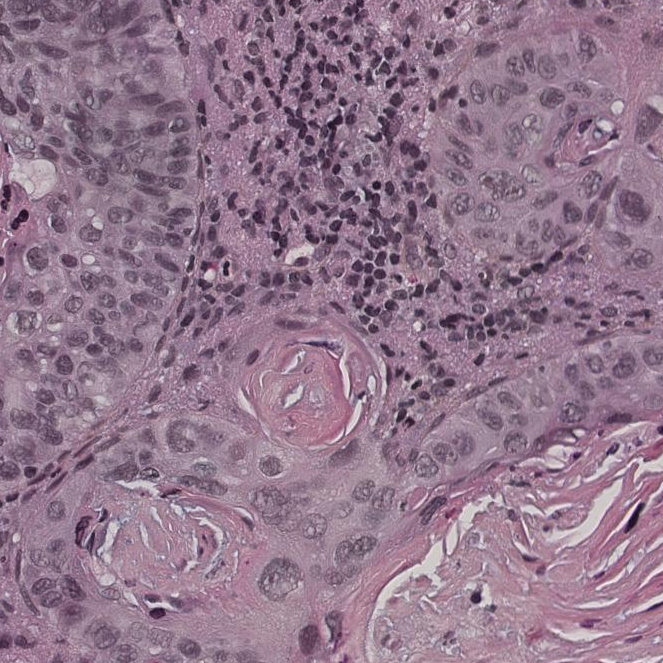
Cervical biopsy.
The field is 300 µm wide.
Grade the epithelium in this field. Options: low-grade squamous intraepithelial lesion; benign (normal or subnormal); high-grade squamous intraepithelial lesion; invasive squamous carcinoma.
Invasive squamous carcinoma.